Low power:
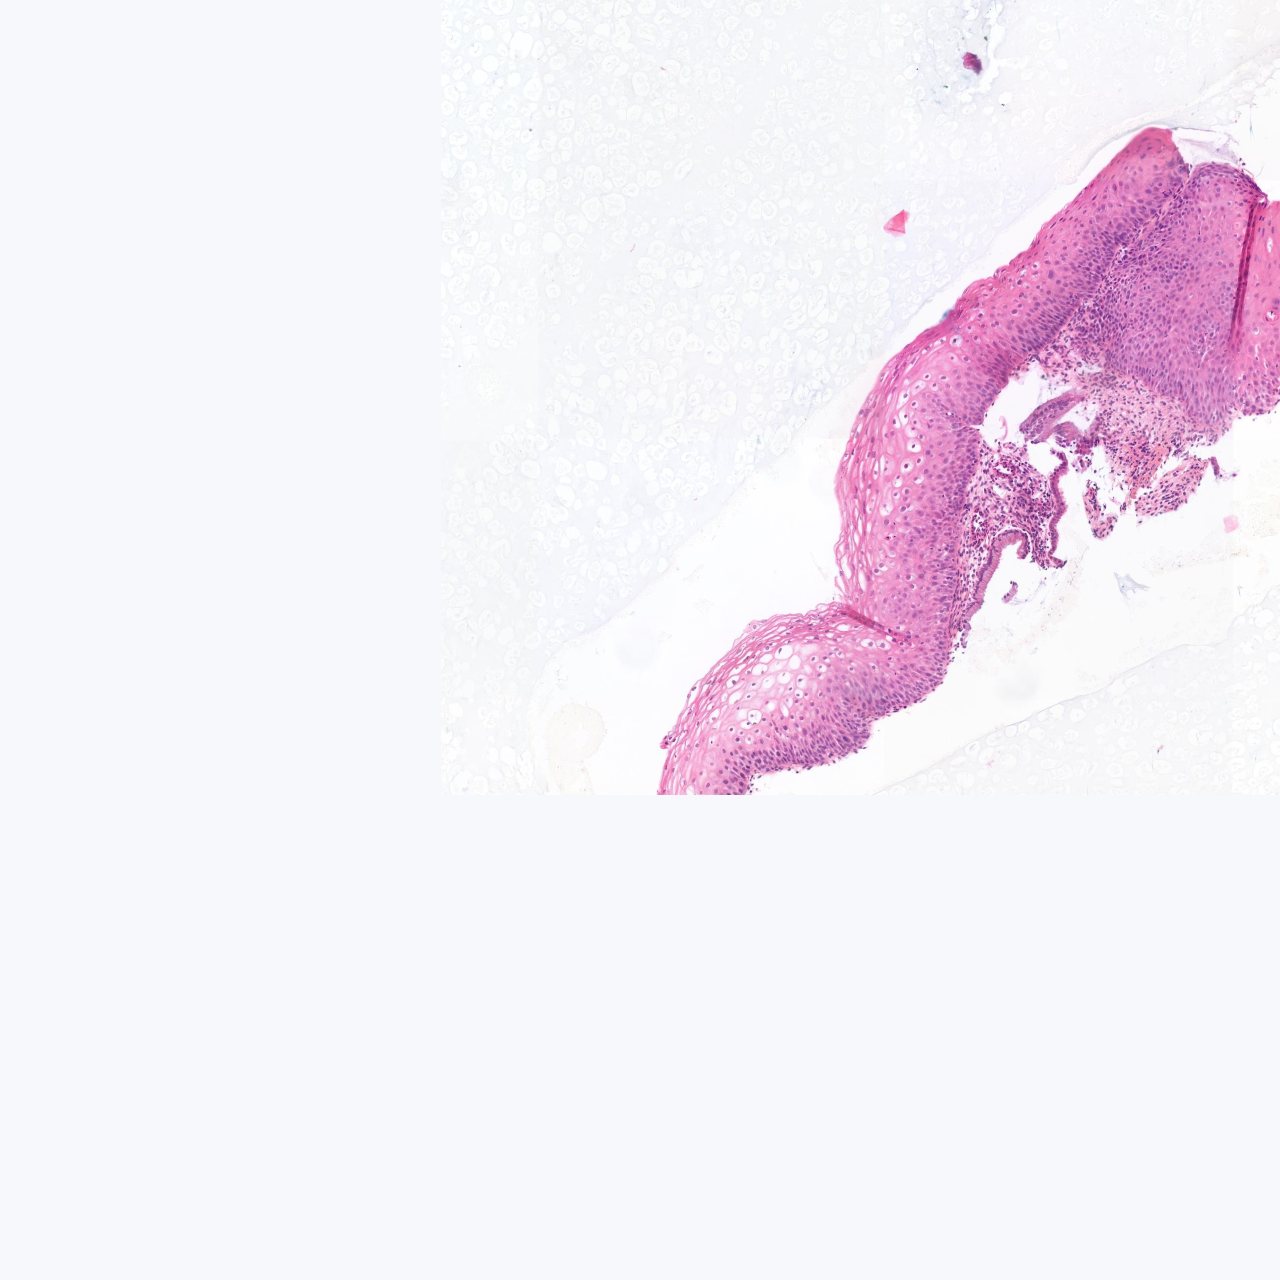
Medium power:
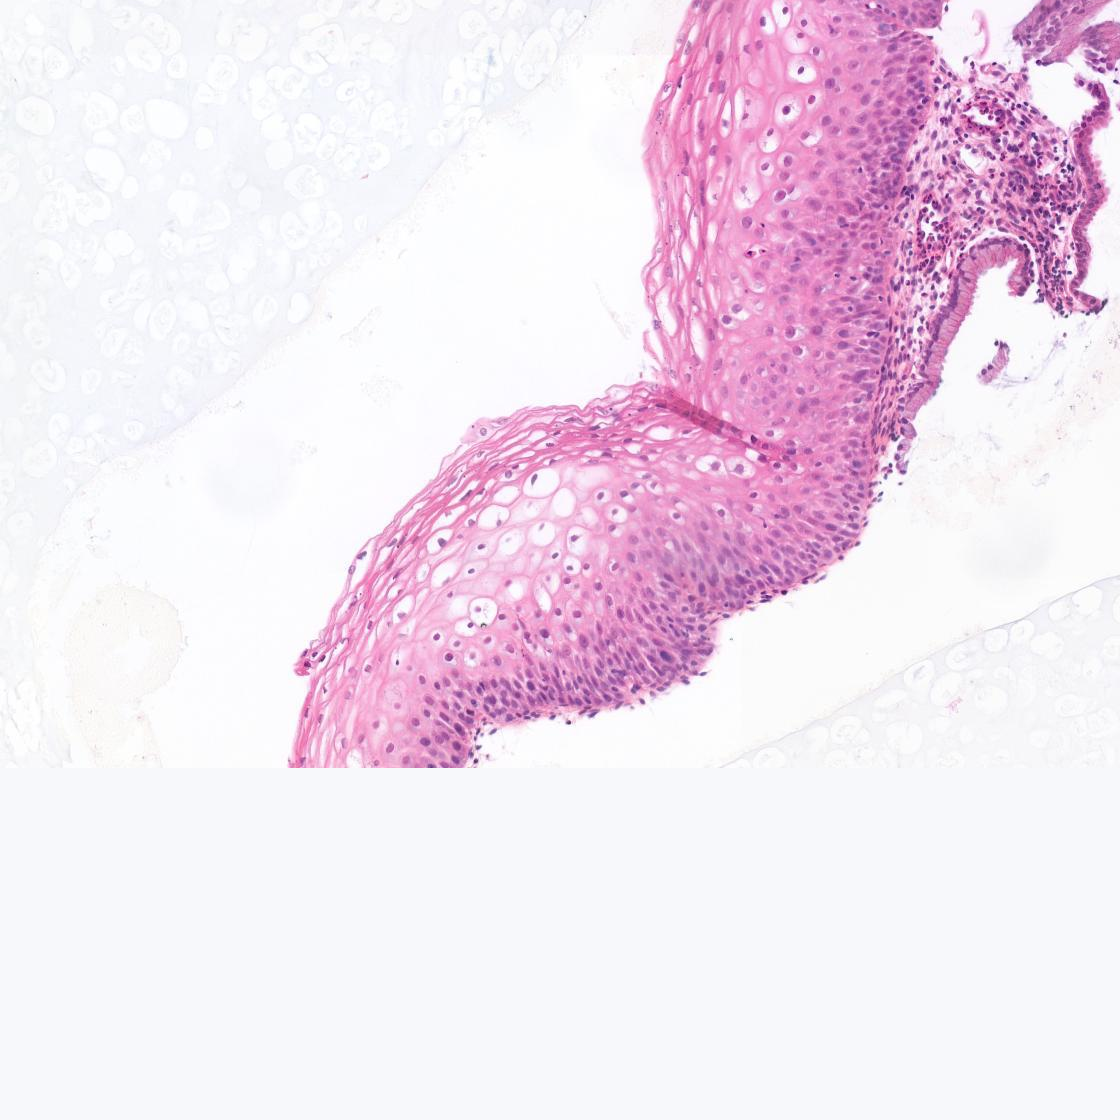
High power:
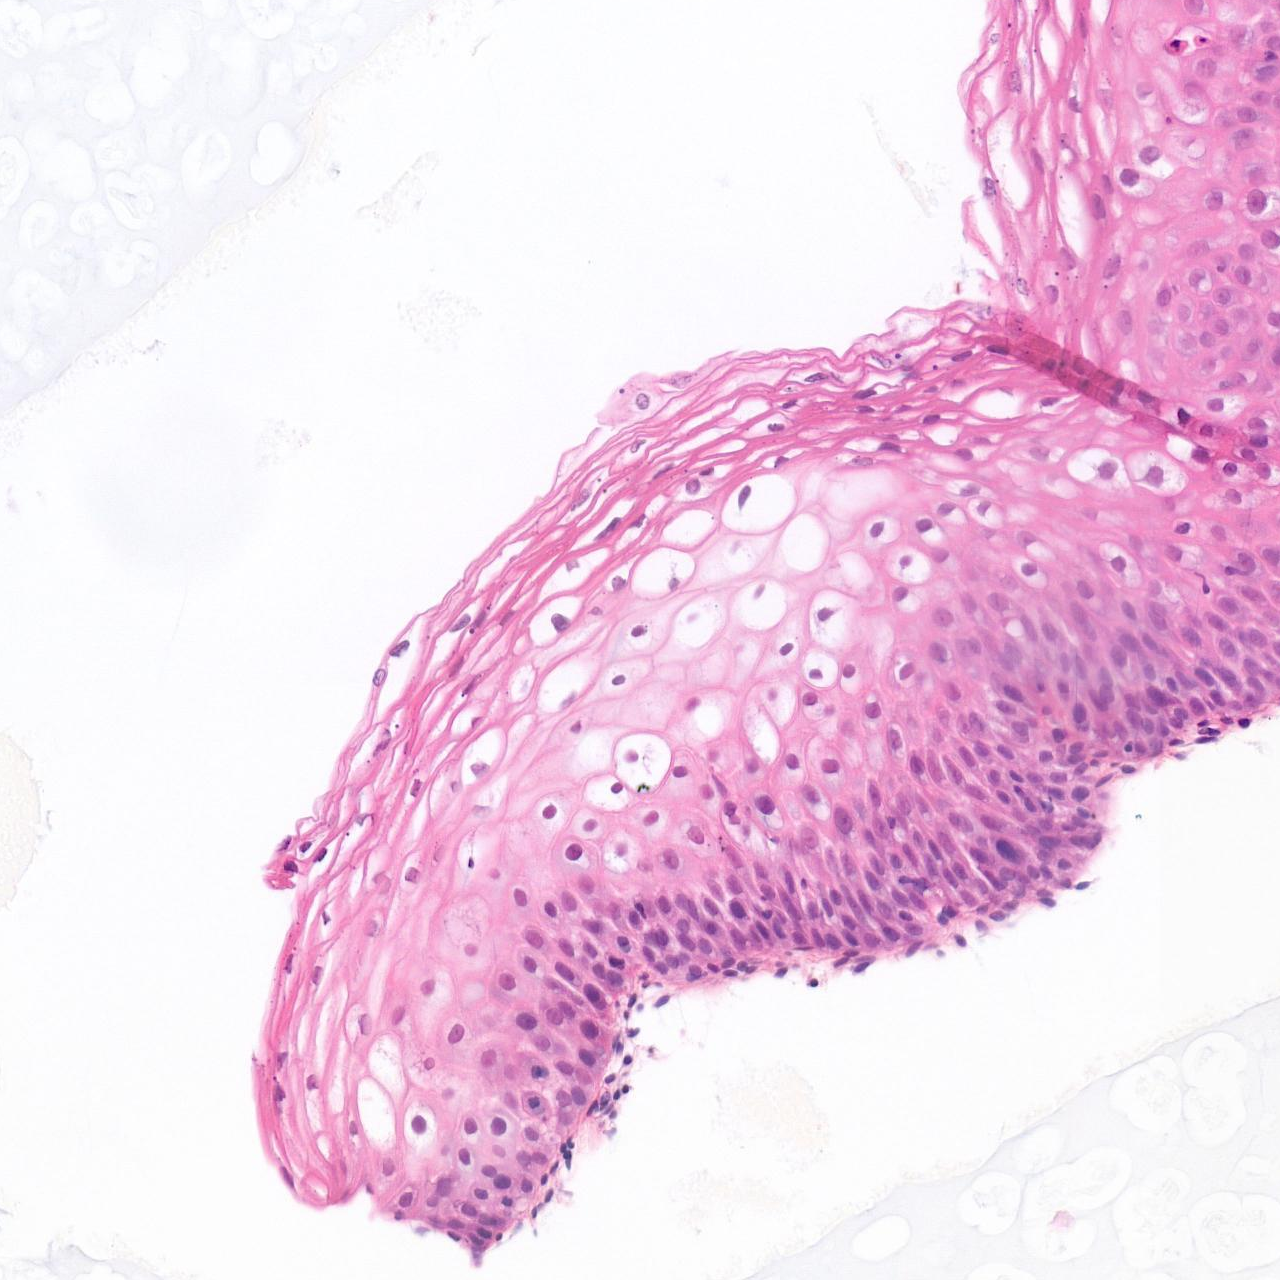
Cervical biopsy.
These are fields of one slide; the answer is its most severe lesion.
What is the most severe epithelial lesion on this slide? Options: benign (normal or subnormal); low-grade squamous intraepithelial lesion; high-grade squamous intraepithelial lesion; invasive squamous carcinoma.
Low-grade squamous intraepithelial lesion.